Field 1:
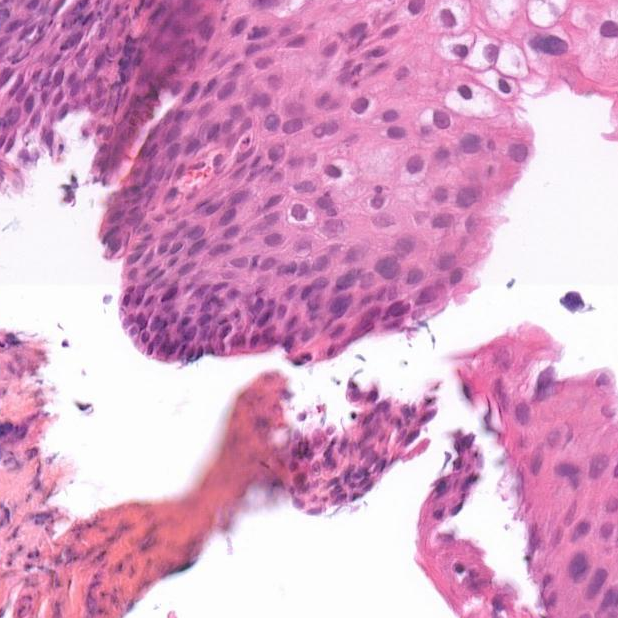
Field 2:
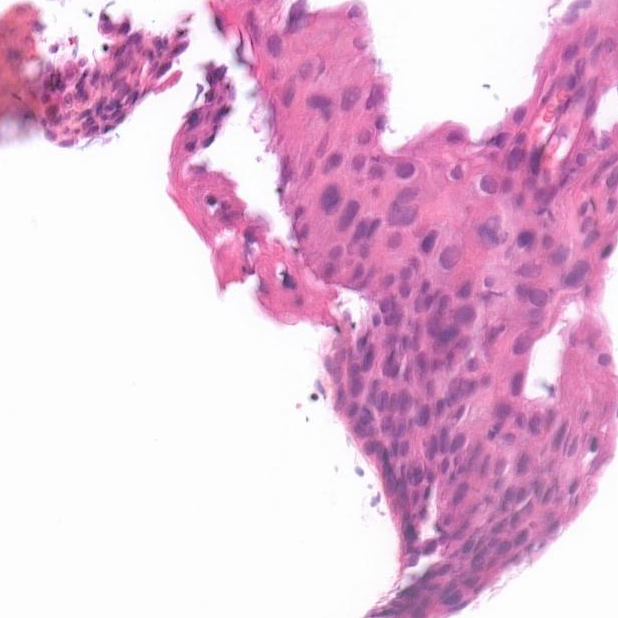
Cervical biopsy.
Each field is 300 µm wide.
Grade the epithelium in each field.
Field 1: LSIL (low-grade squamous intraepithelial lesion).
Field 2: LSIL (low-grade squamous intraepithelial lesion).